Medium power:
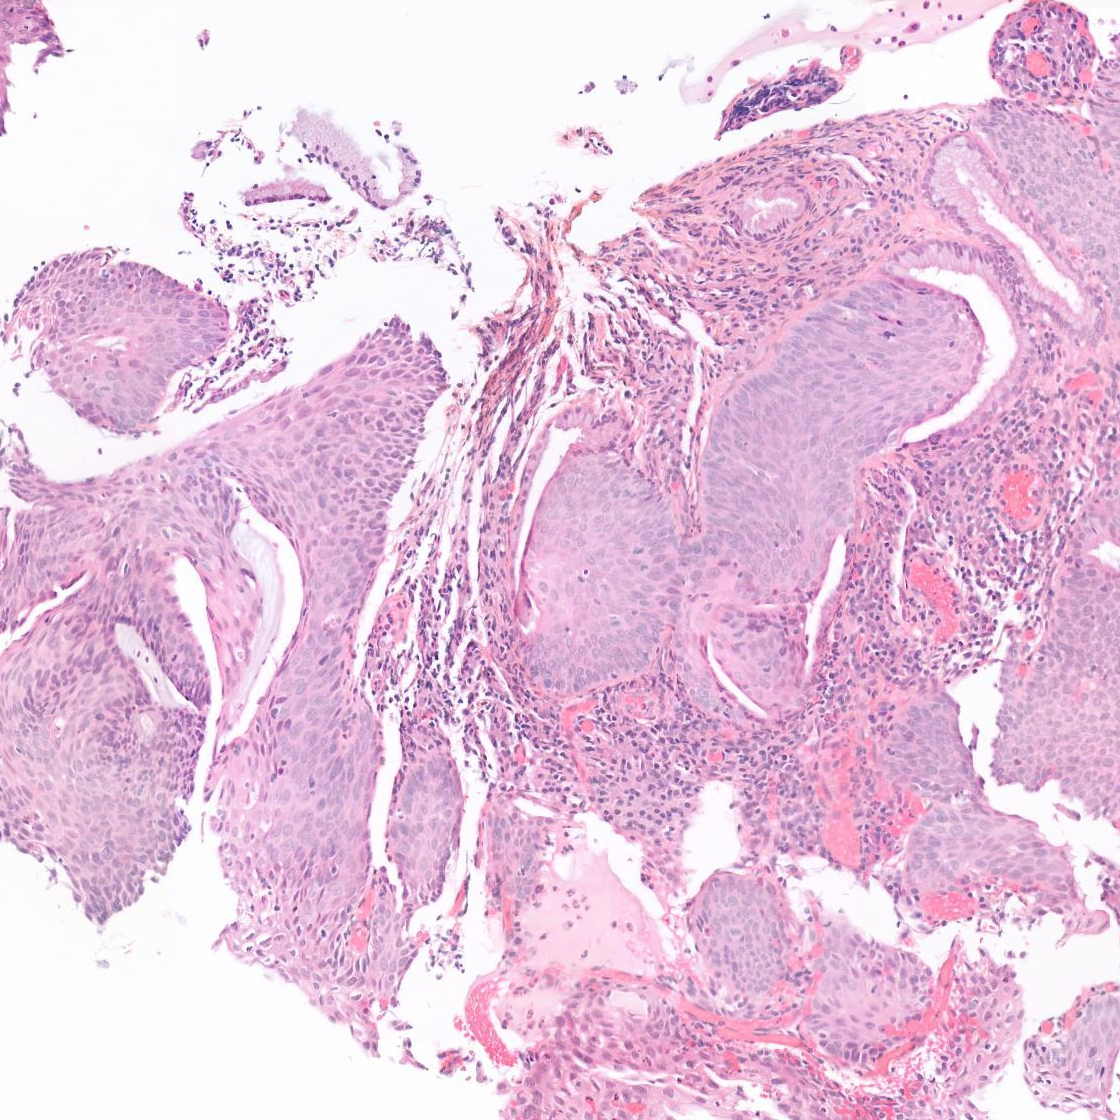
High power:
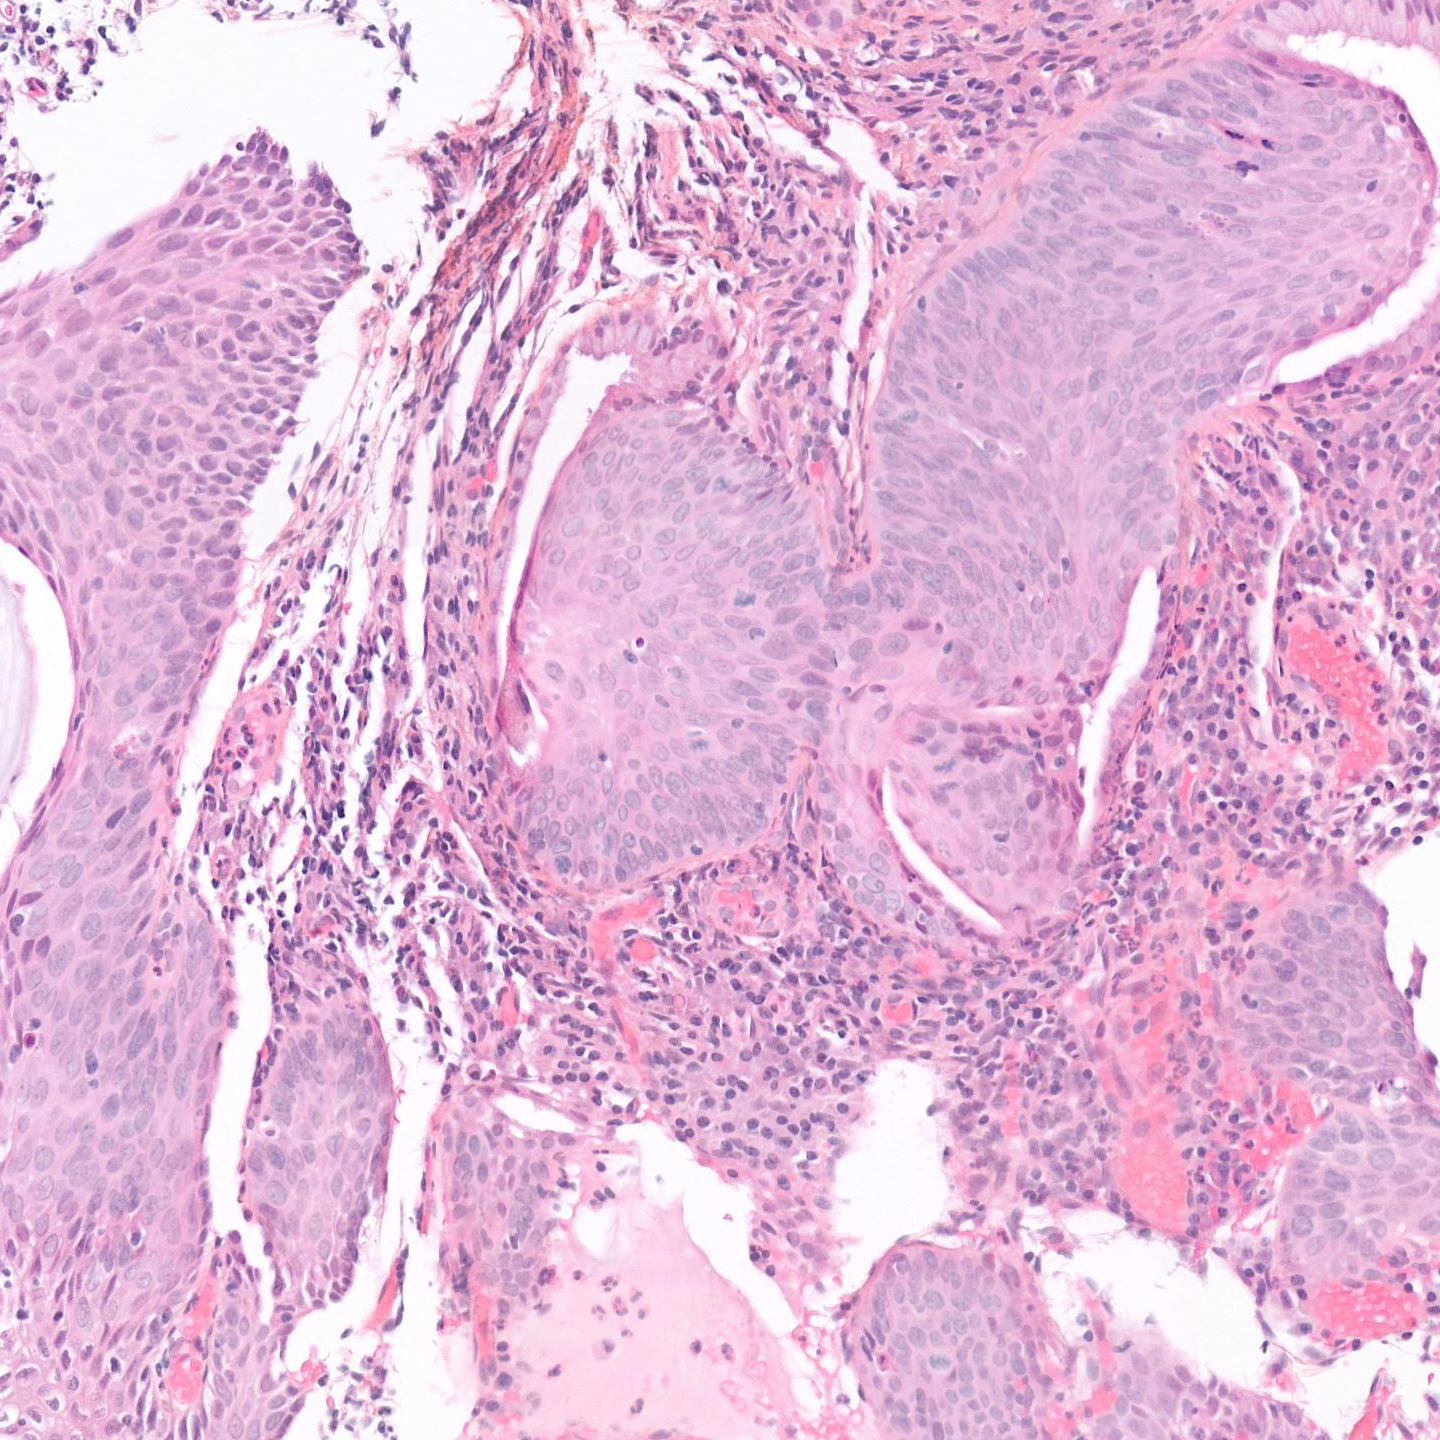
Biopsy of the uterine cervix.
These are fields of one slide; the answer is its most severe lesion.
Slide grade: HSIL (high-grade squamous intraepithelial lesion).